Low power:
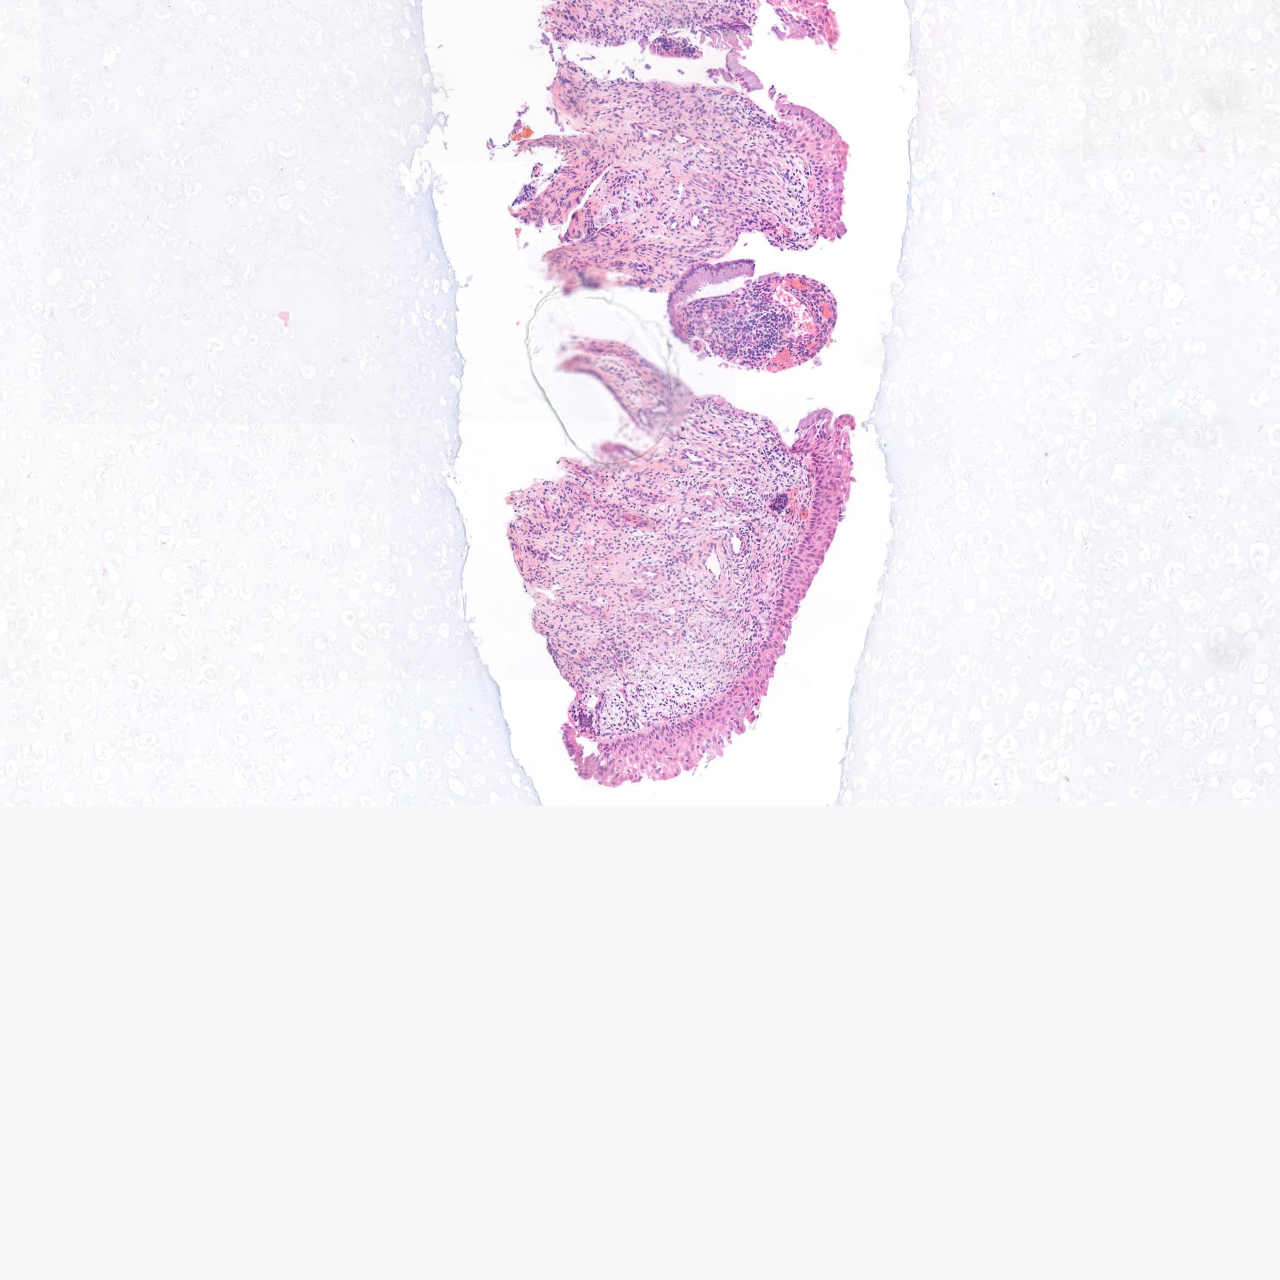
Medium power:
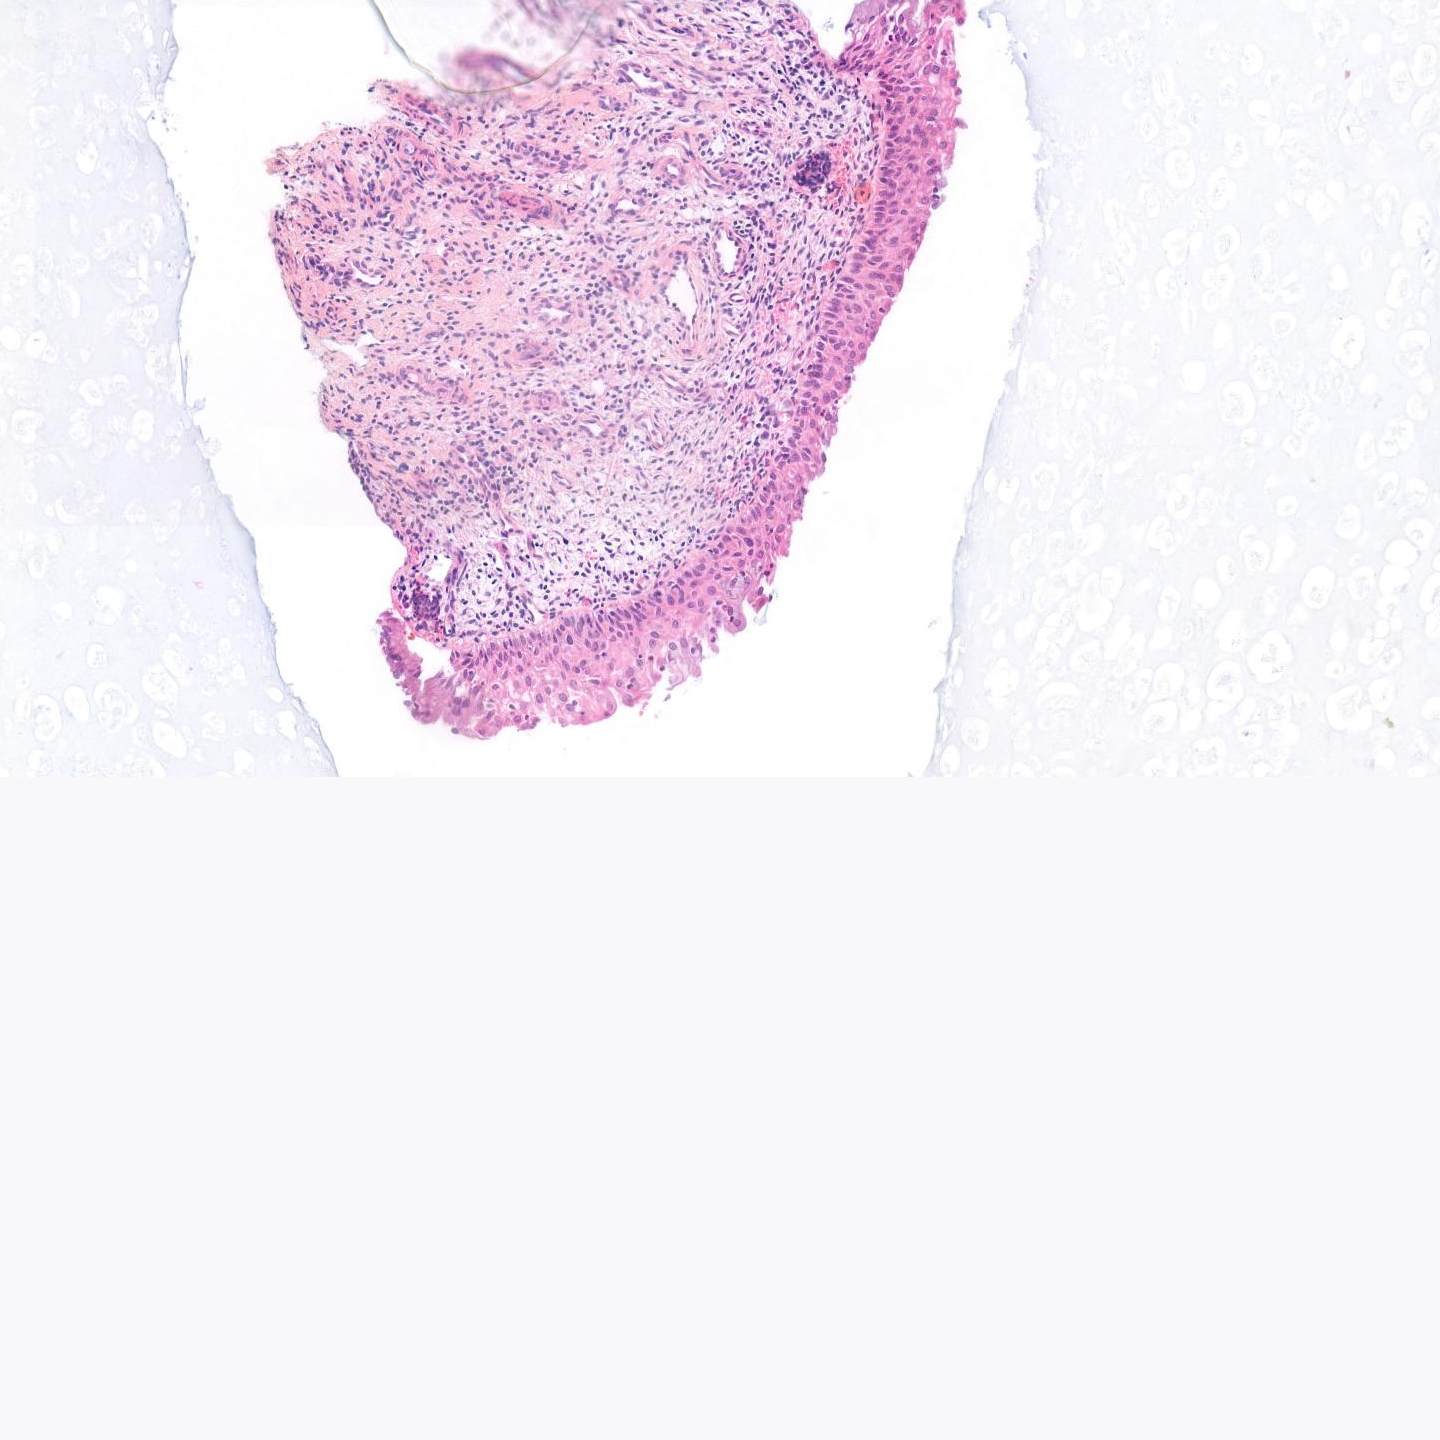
Biopsy of the uterine cervix.
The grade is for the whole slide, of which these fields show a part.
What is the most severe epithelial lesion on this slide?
Most severe finding on the slide: benign.